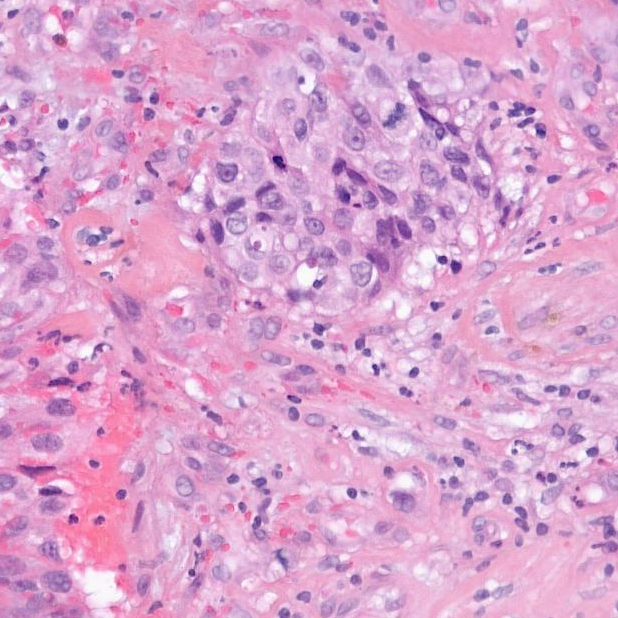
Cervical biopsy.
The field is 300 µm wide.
Invasive cancer (squamous carcinoma).